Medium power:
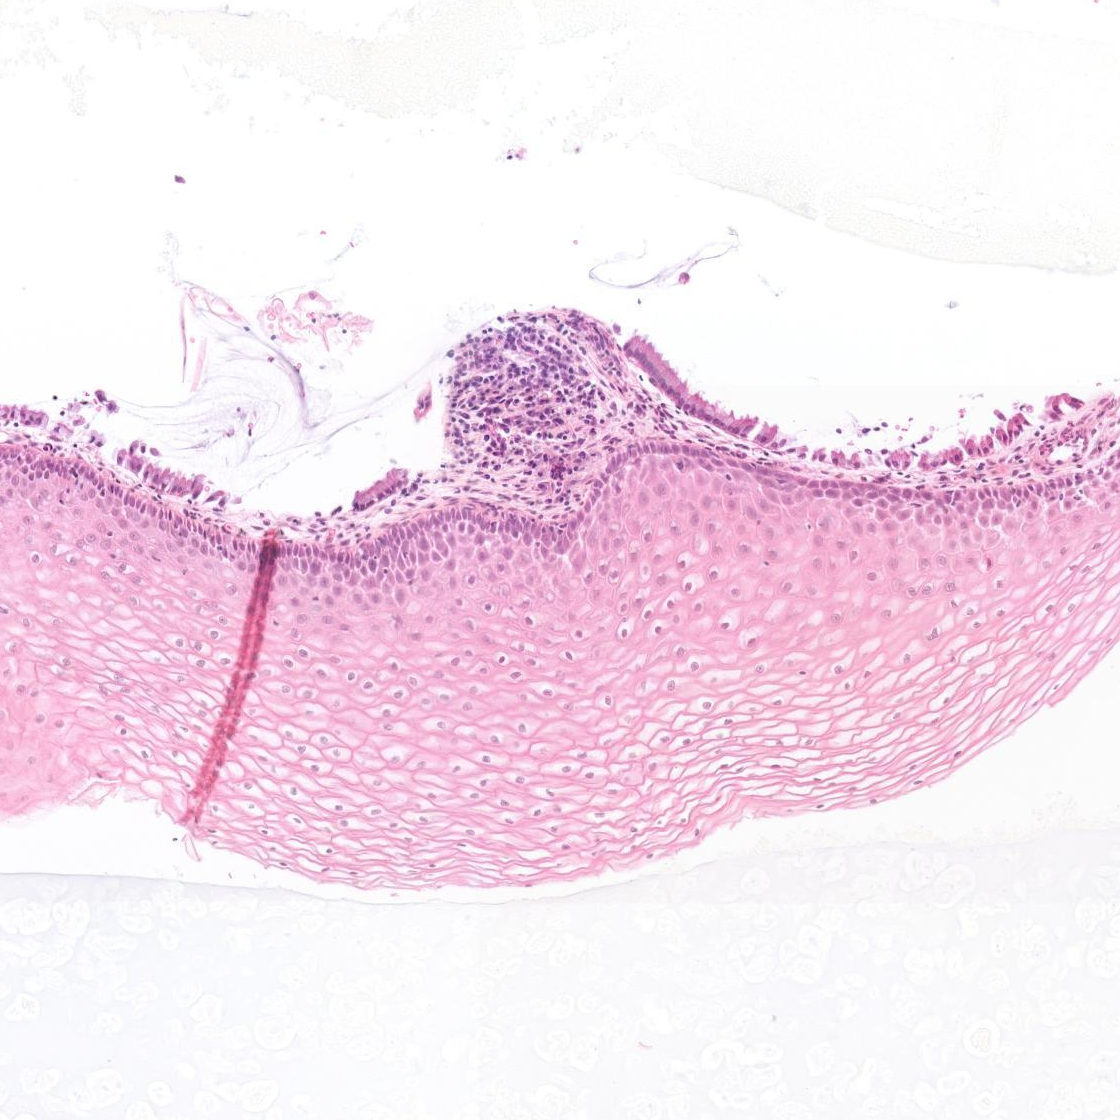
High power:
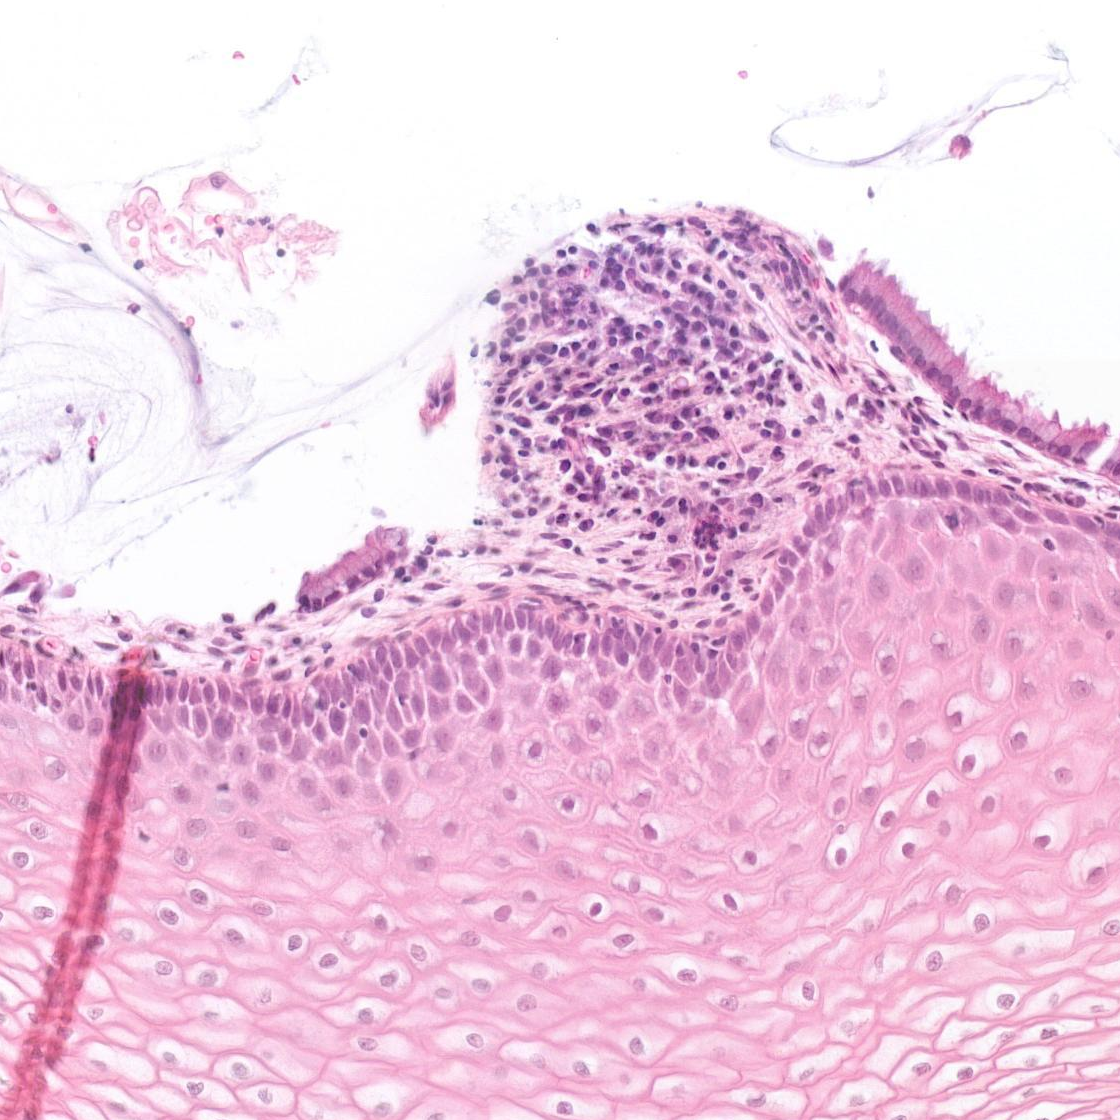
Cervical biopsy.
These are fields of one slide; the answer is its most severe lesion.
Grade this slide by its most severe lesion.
Most severe finding on the slide: benign.